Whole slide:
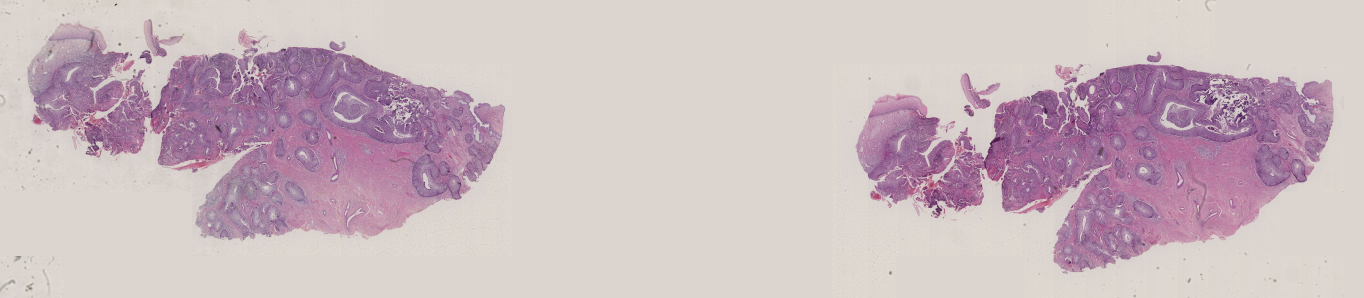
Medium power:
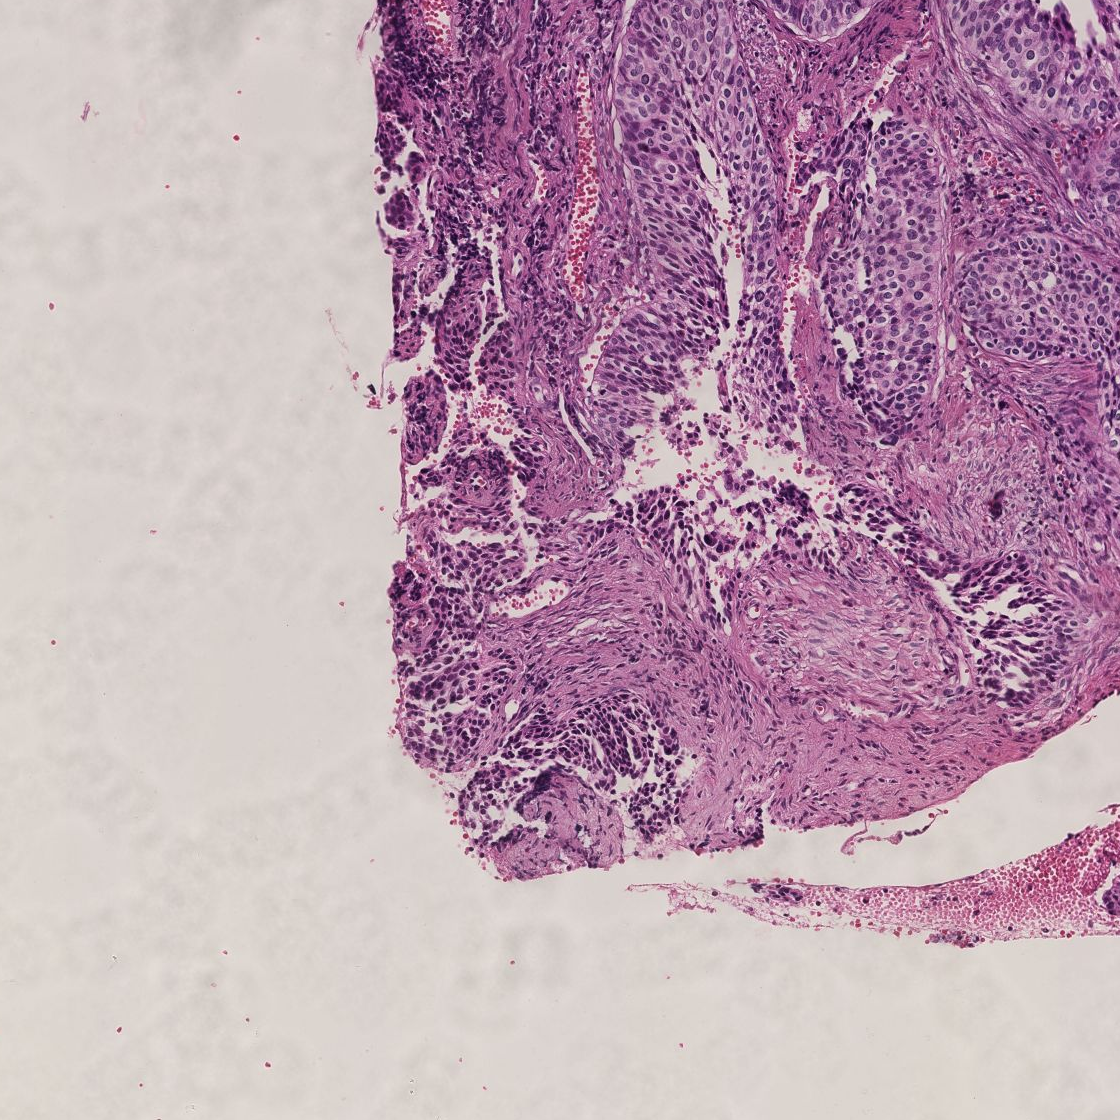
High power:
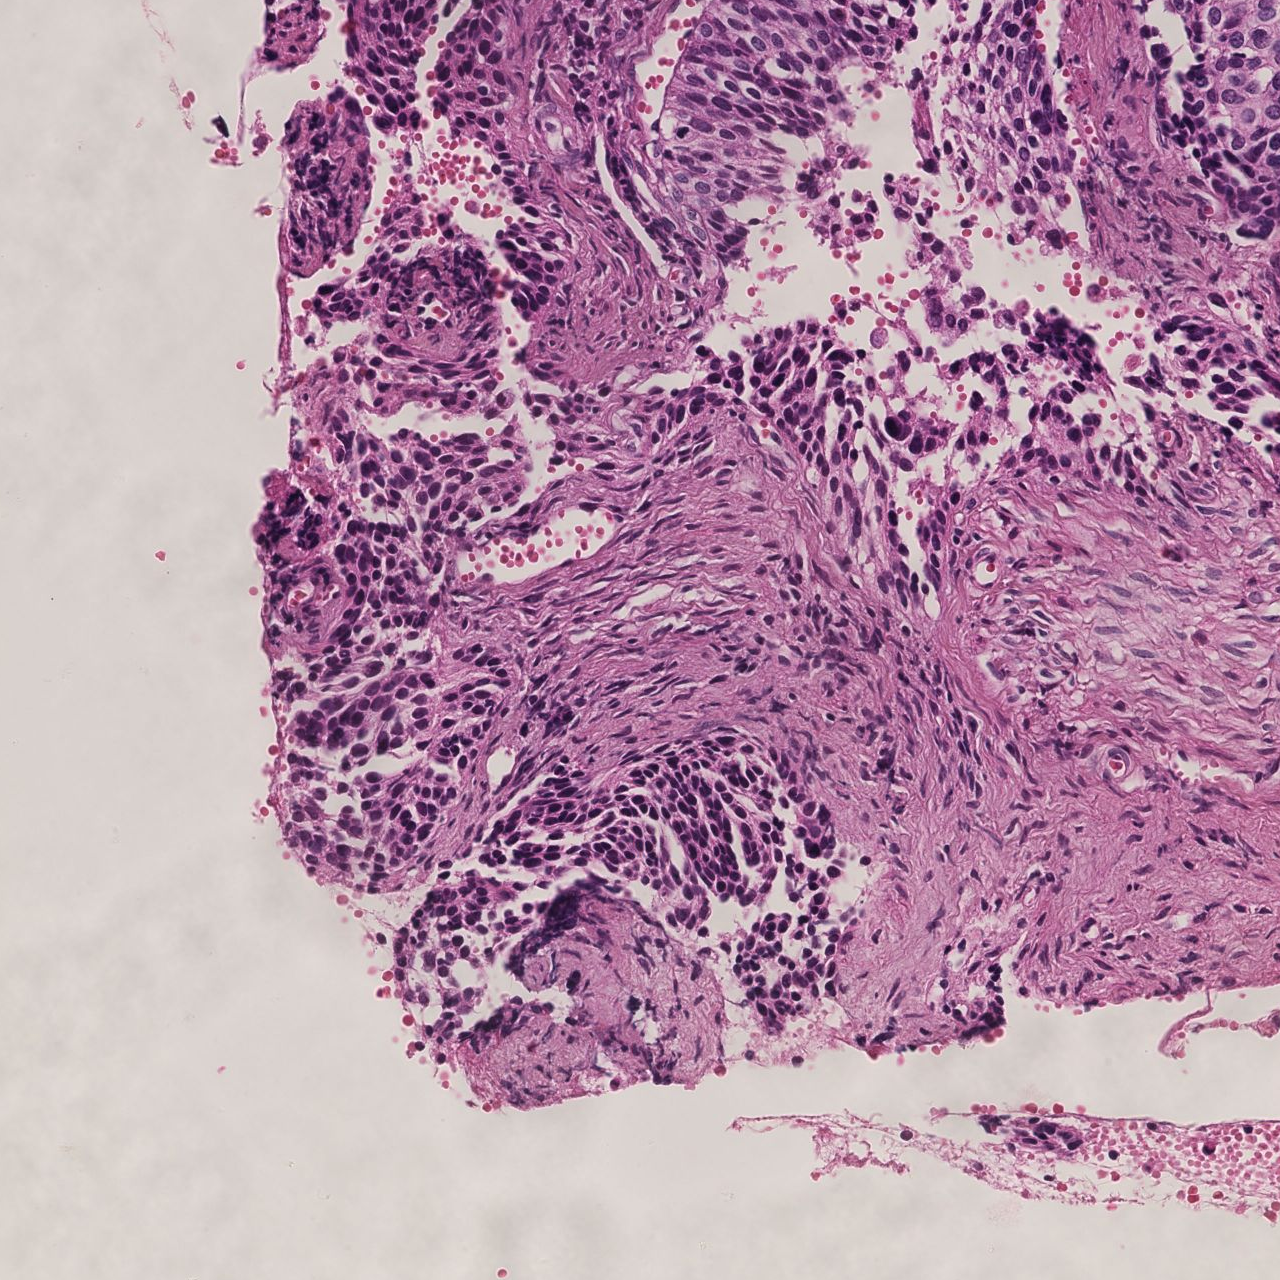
Cervical conization.
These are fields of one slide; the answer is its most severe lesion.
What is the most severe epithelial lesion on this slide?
Invasive squamous carcinoma.